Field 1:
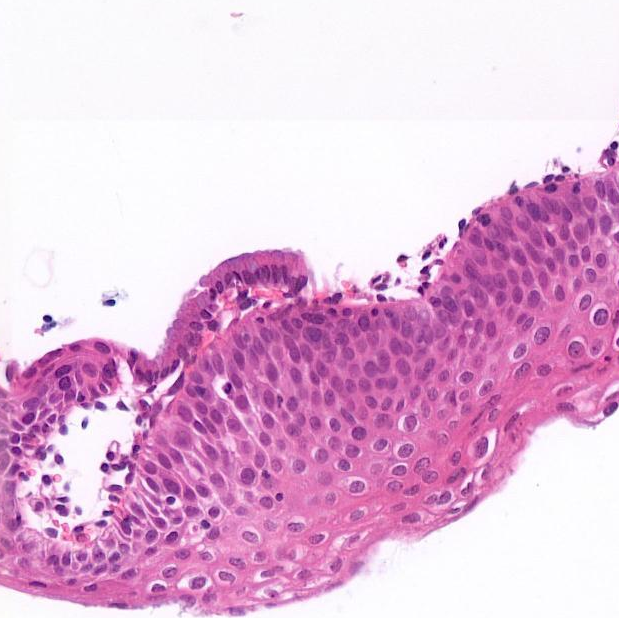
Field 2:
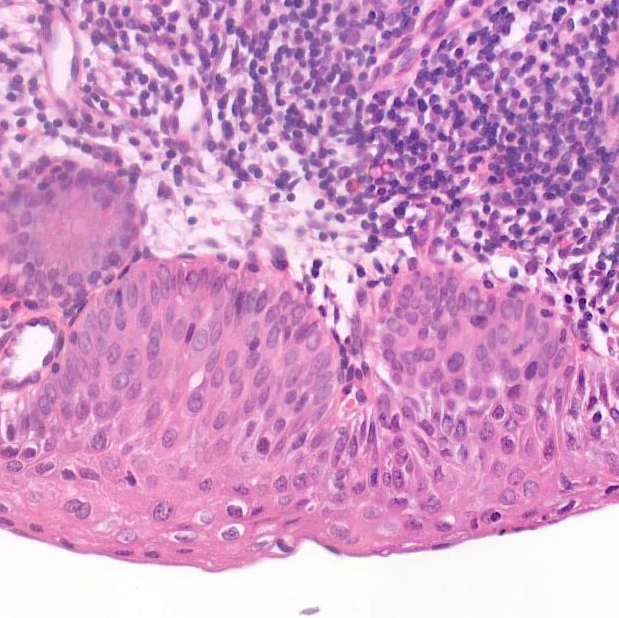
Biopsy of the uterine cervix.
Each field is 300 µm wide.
Field 1: LSIL (low-grade squamous intraepithelial lesion).
Field 2: LSIL (low-grade squamous intraepithelial lesion).